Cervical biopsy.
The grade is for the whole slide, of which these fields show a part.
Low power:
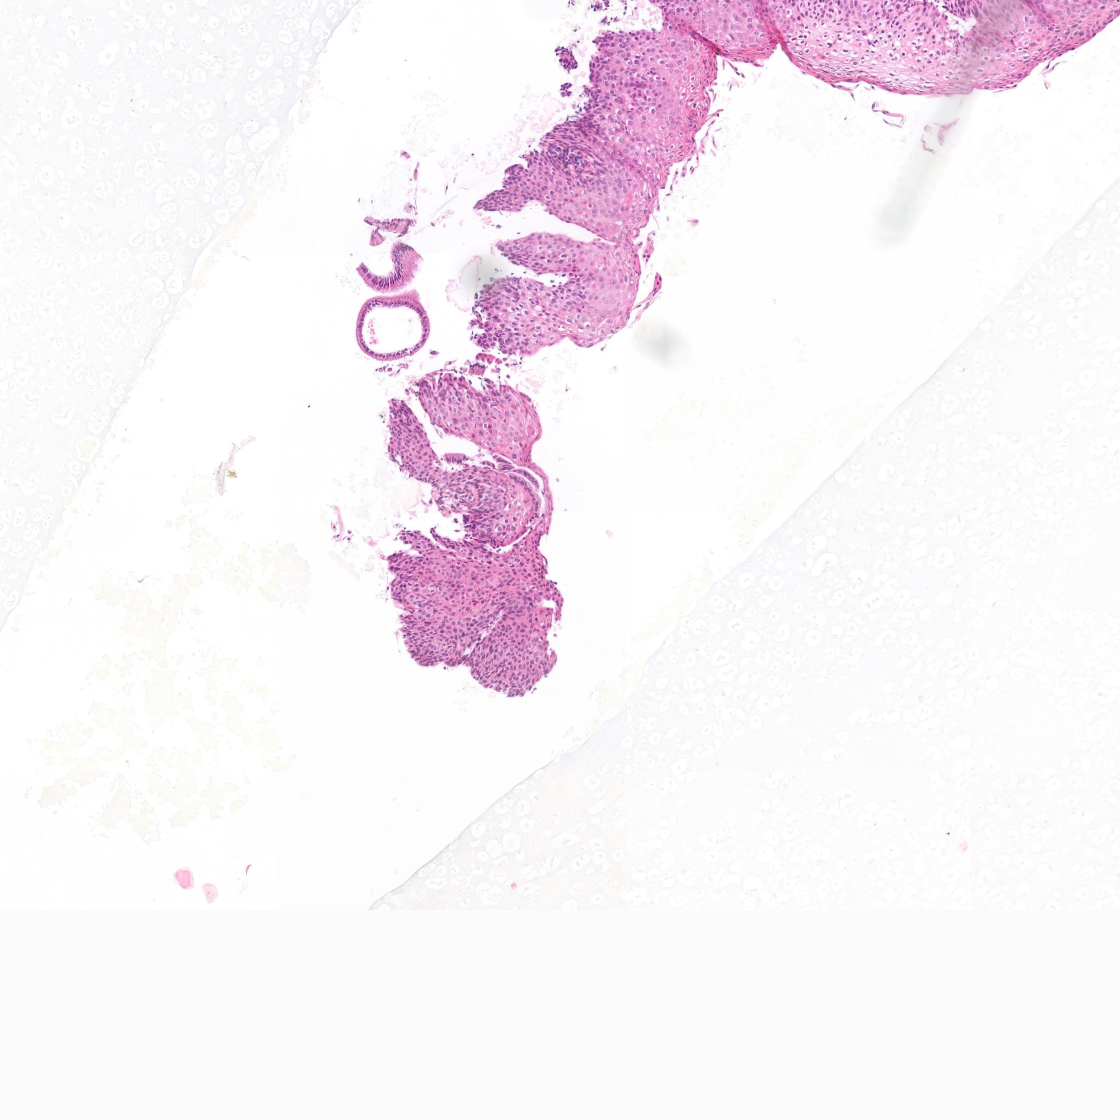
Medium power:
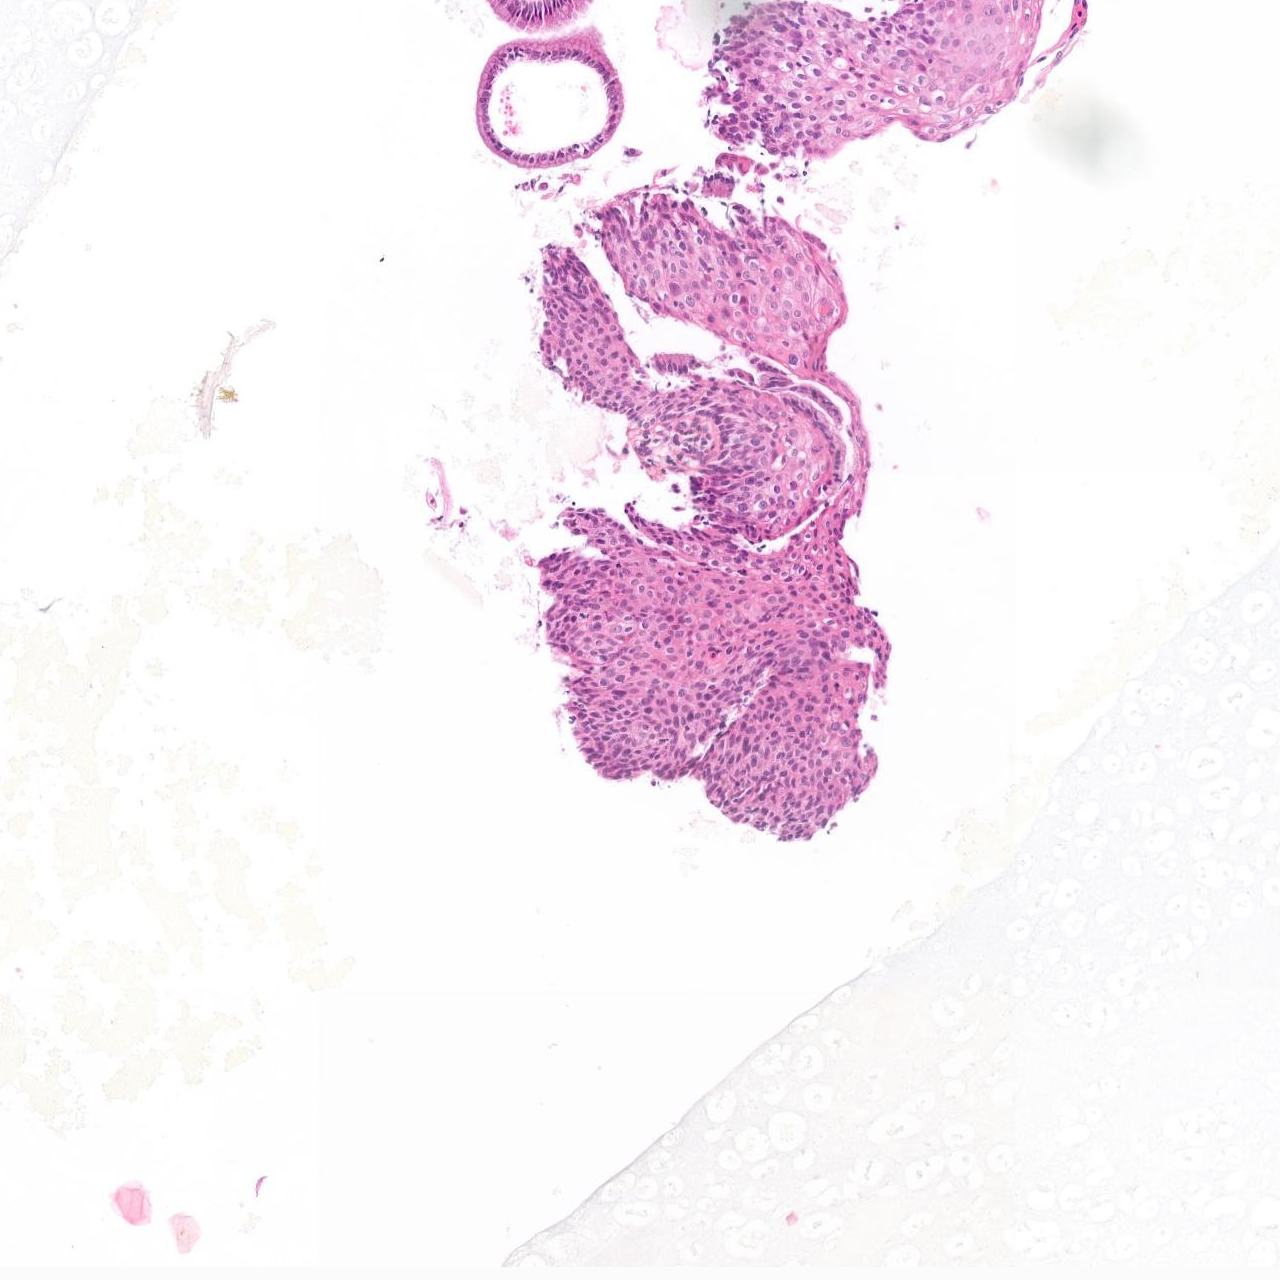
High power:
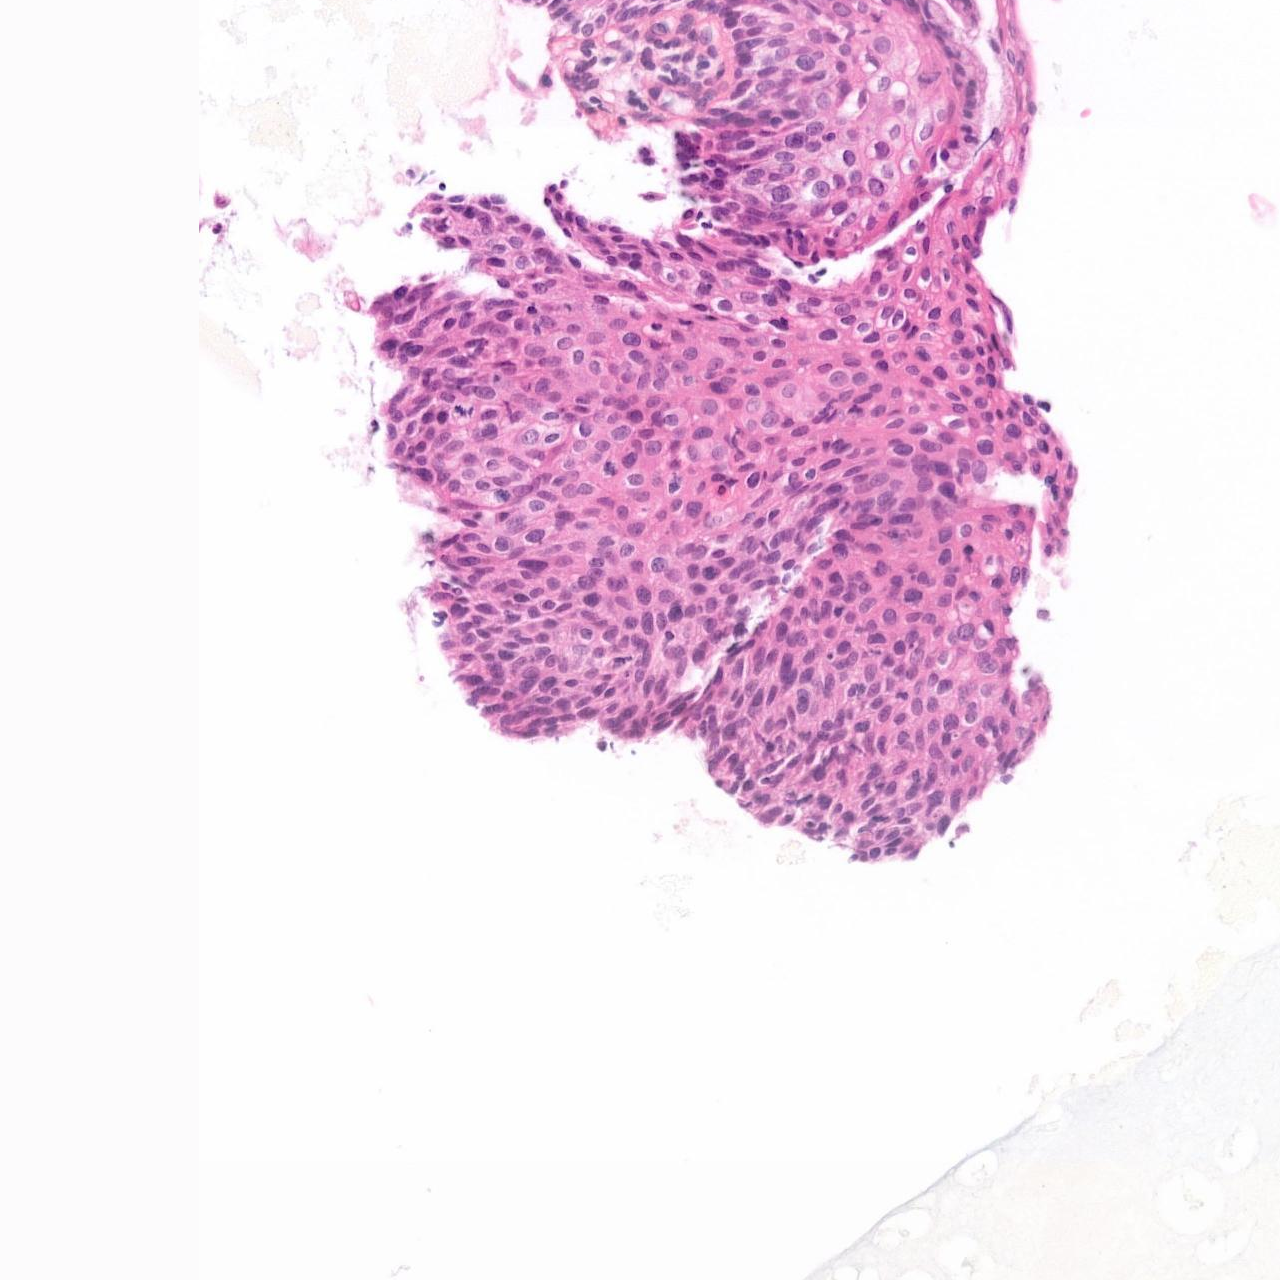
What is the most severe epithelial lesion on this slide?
Slide grade: high-grade squamous intraepithelial lesion.